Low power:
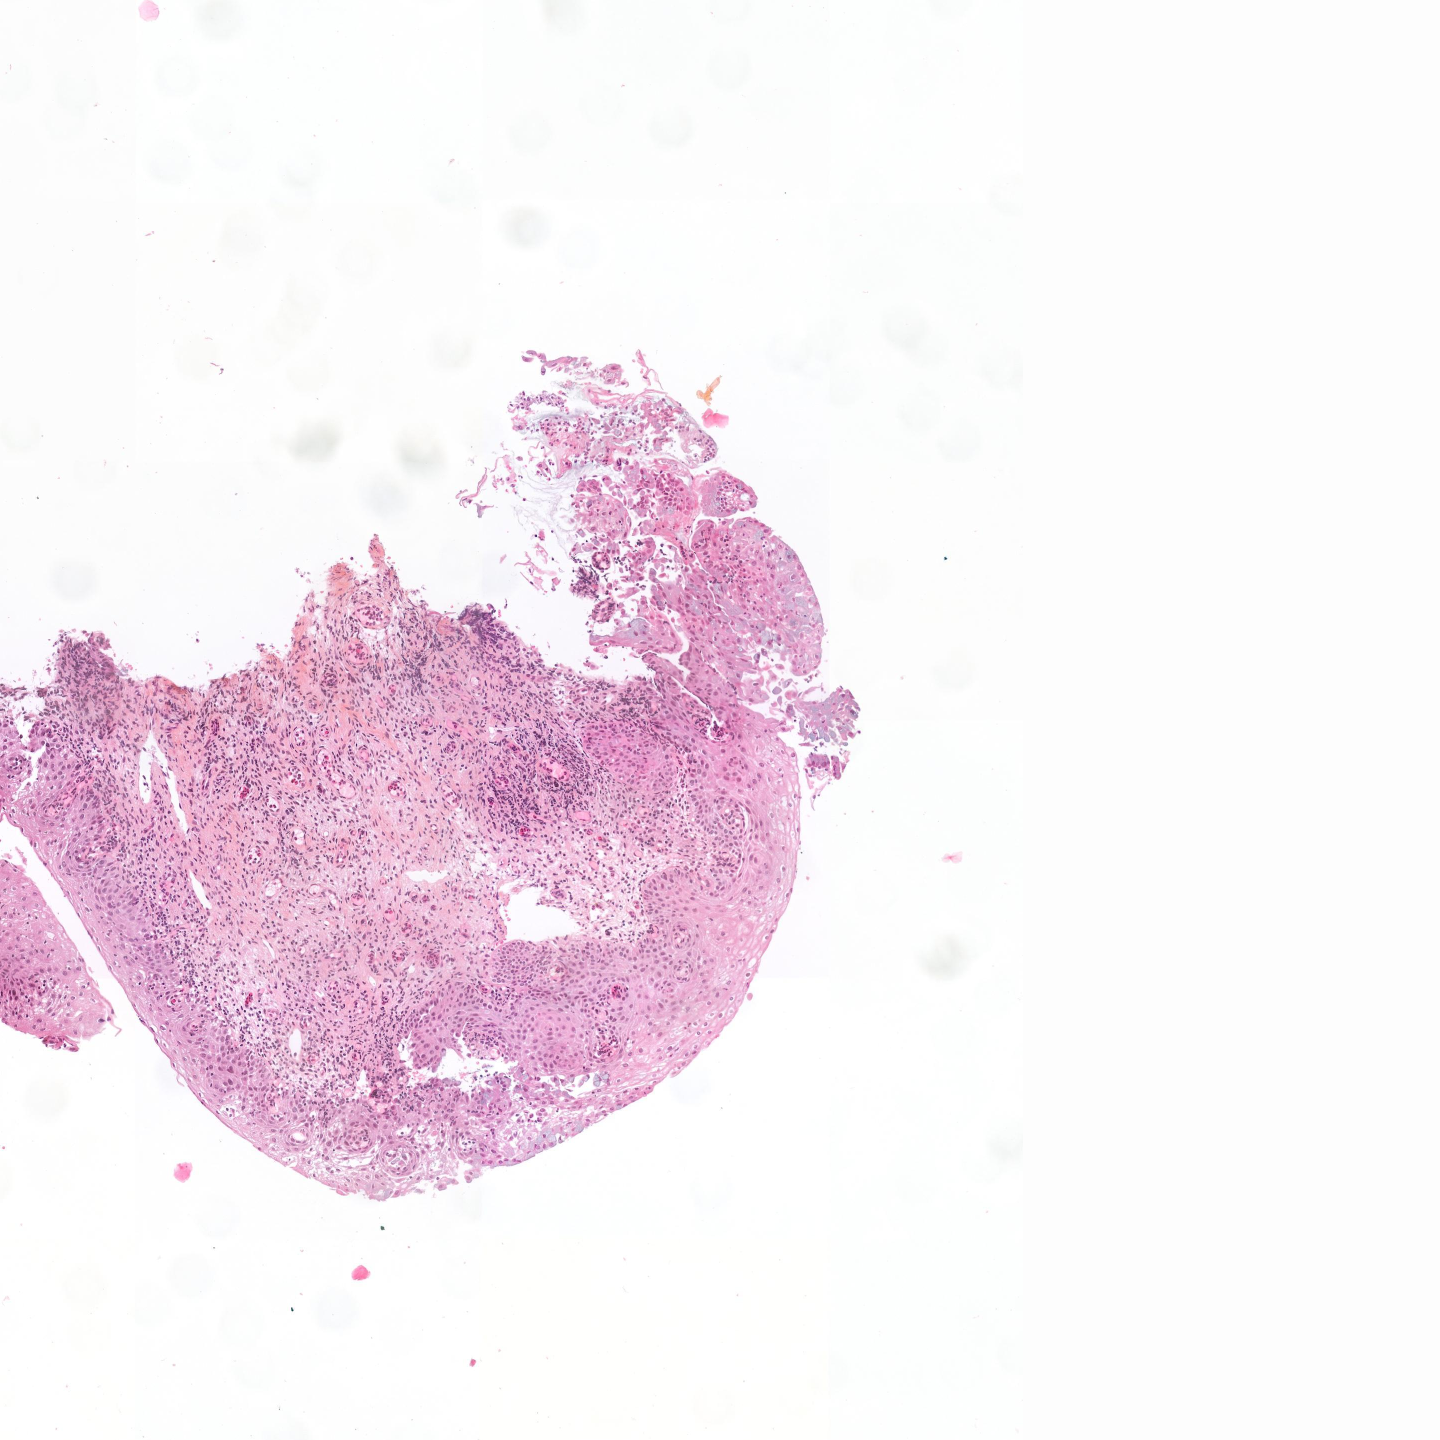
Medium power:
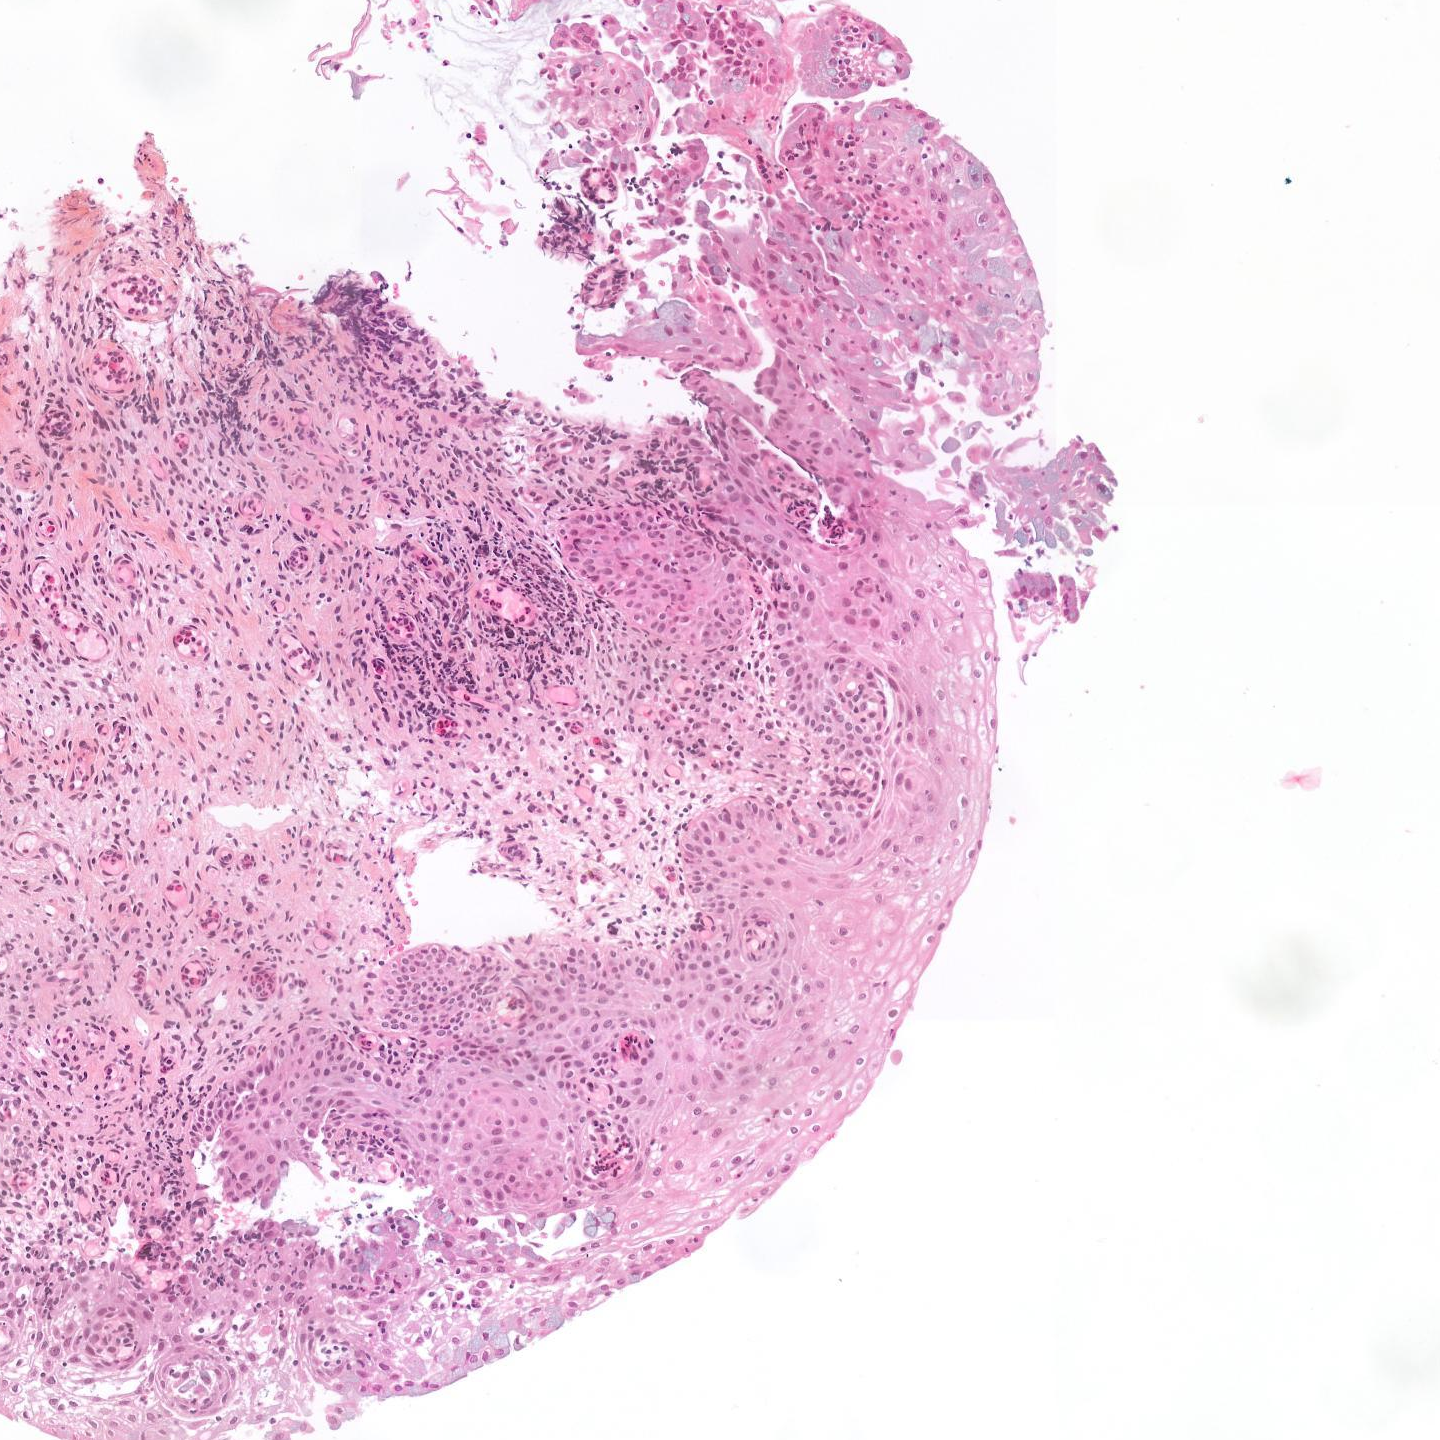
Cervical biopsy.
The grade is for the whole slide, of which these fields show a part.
Slide grade: benign (normal or subnormal).